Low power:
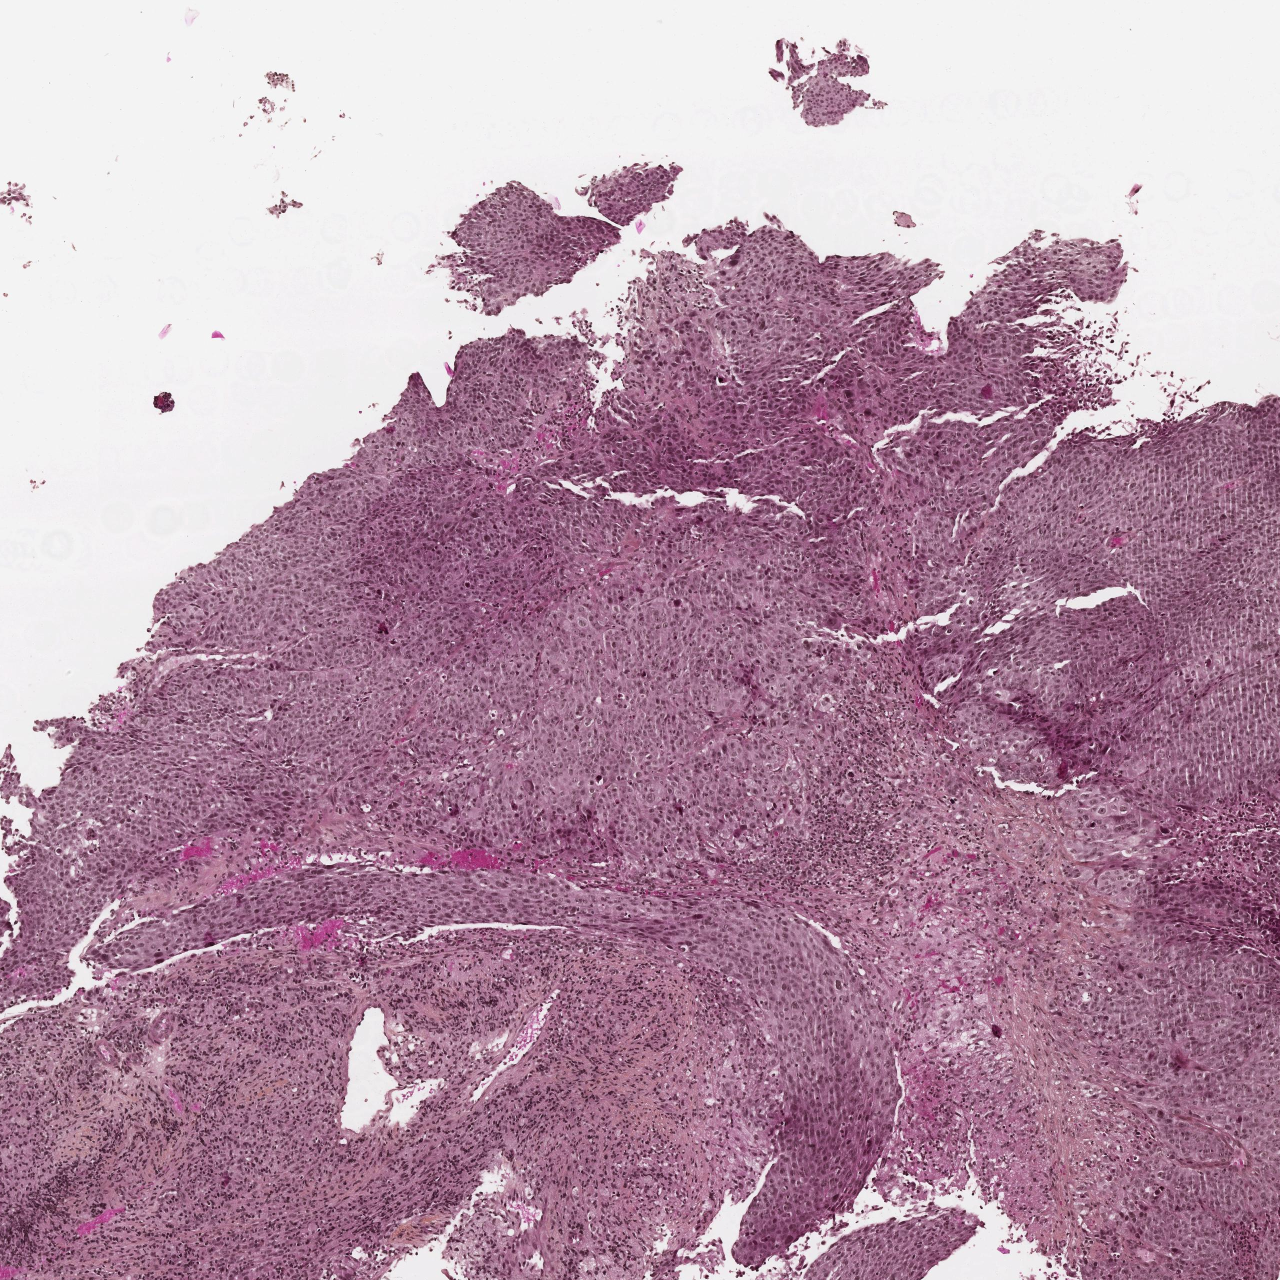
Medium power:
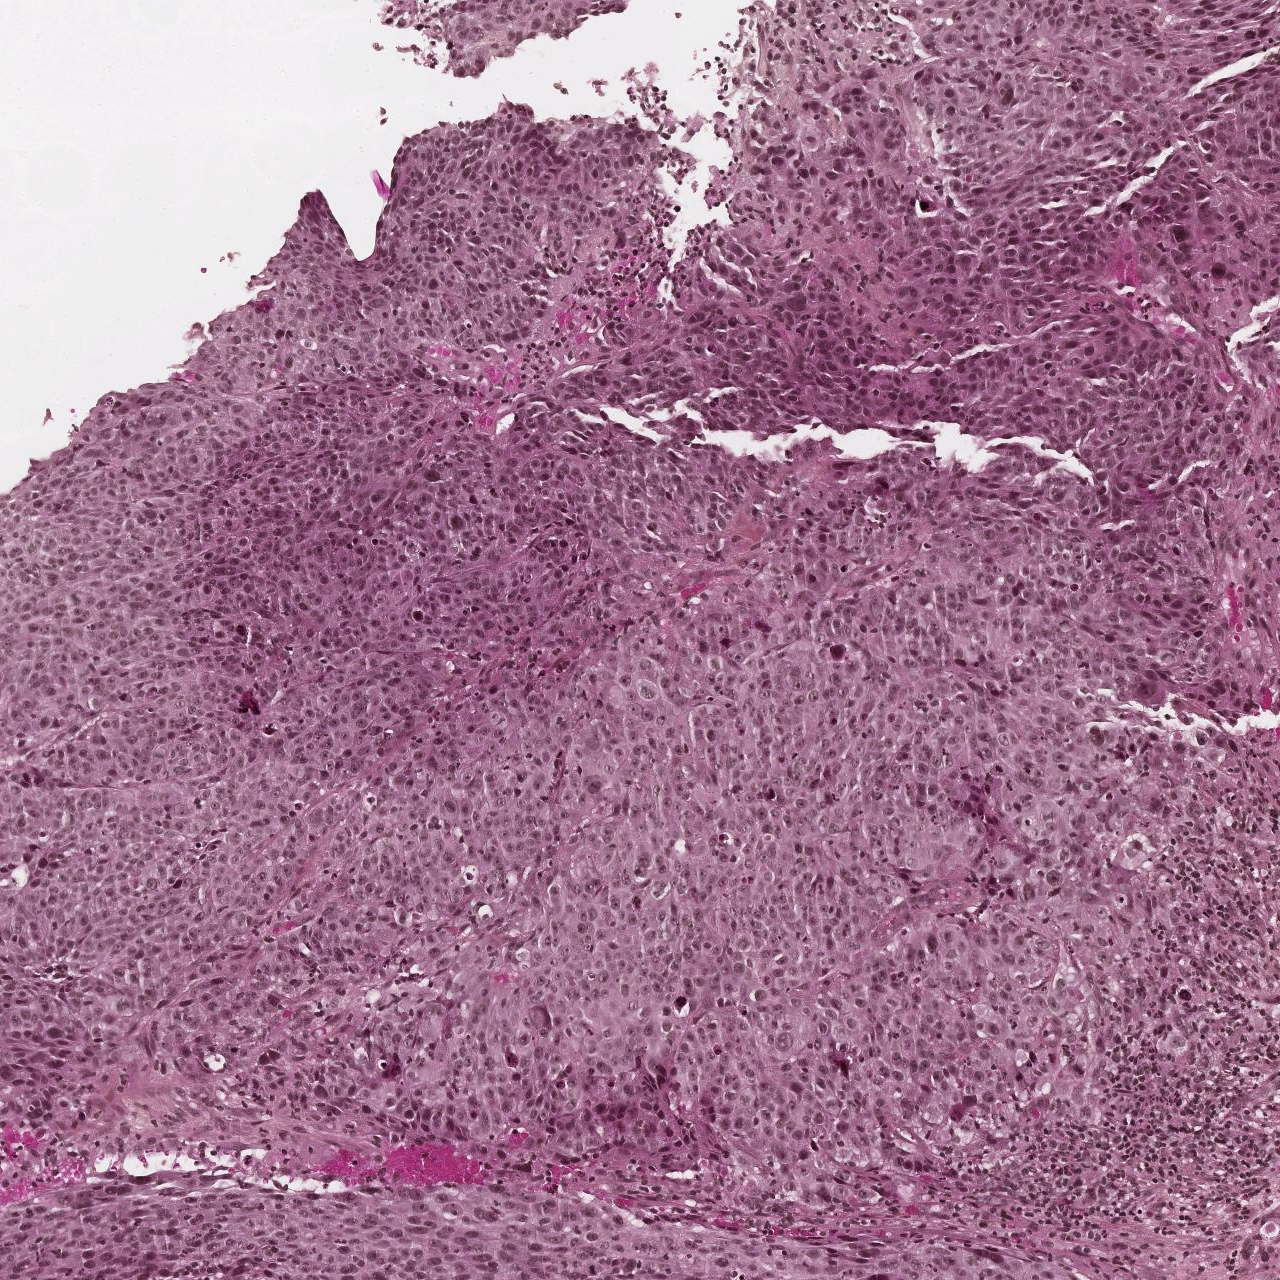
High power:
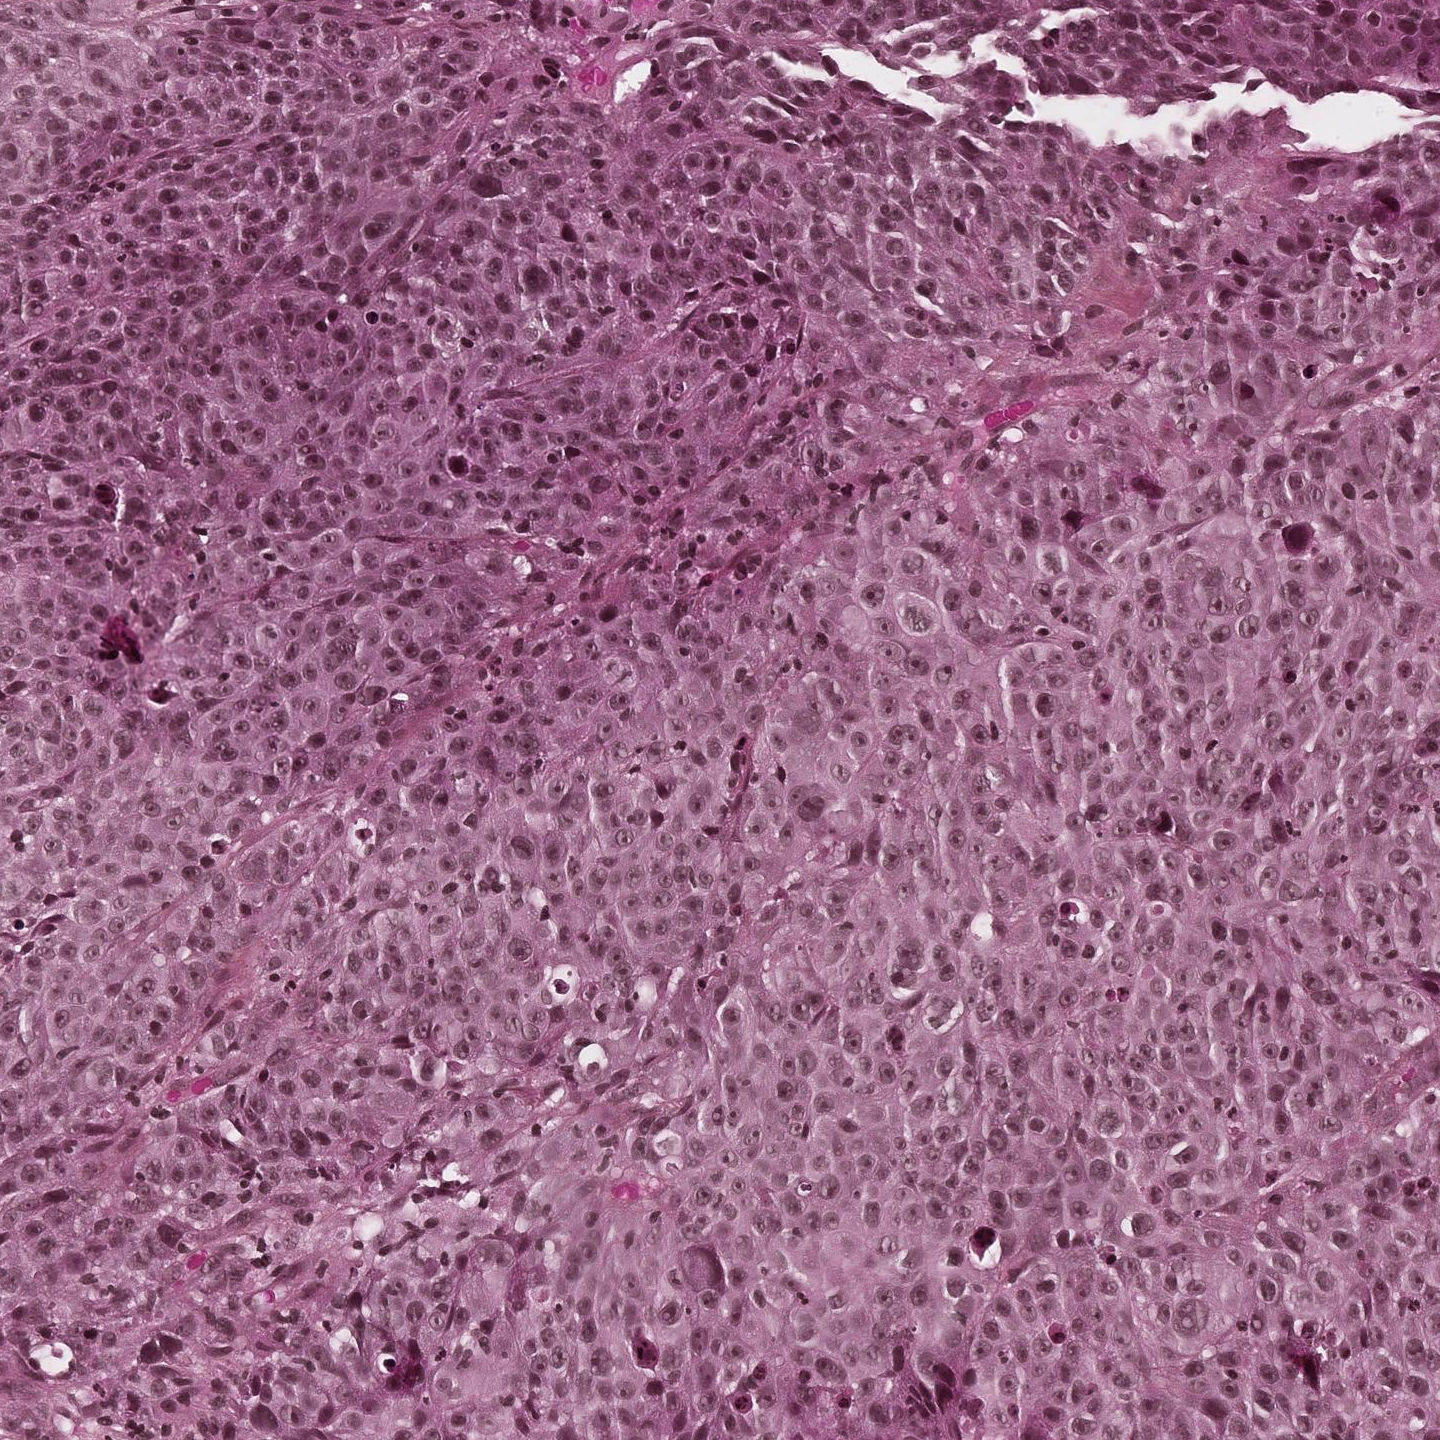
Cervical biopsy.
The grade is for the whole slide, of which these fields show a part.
Slide grade: invasive cancer (squamous carcinoma).